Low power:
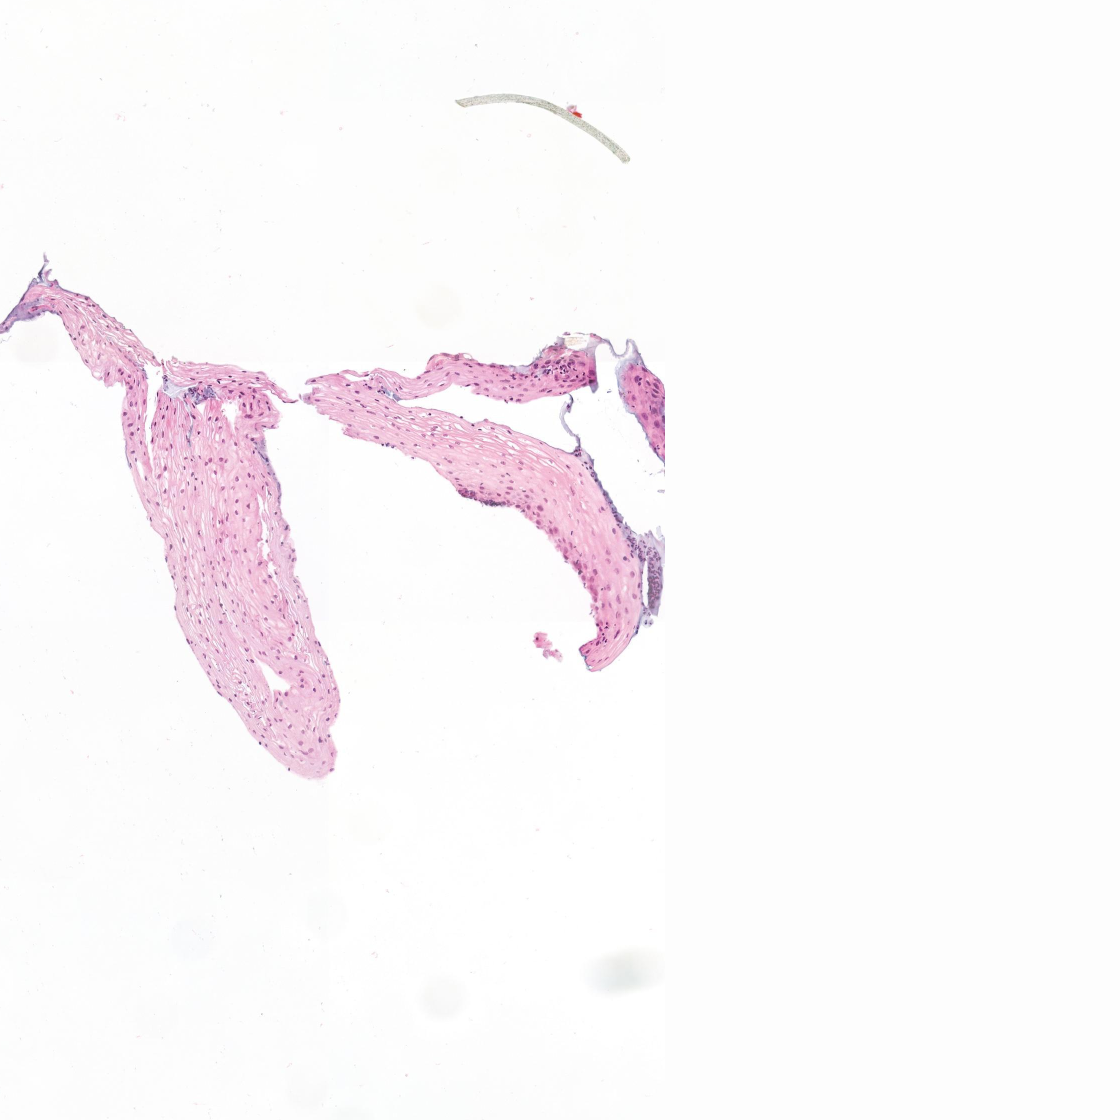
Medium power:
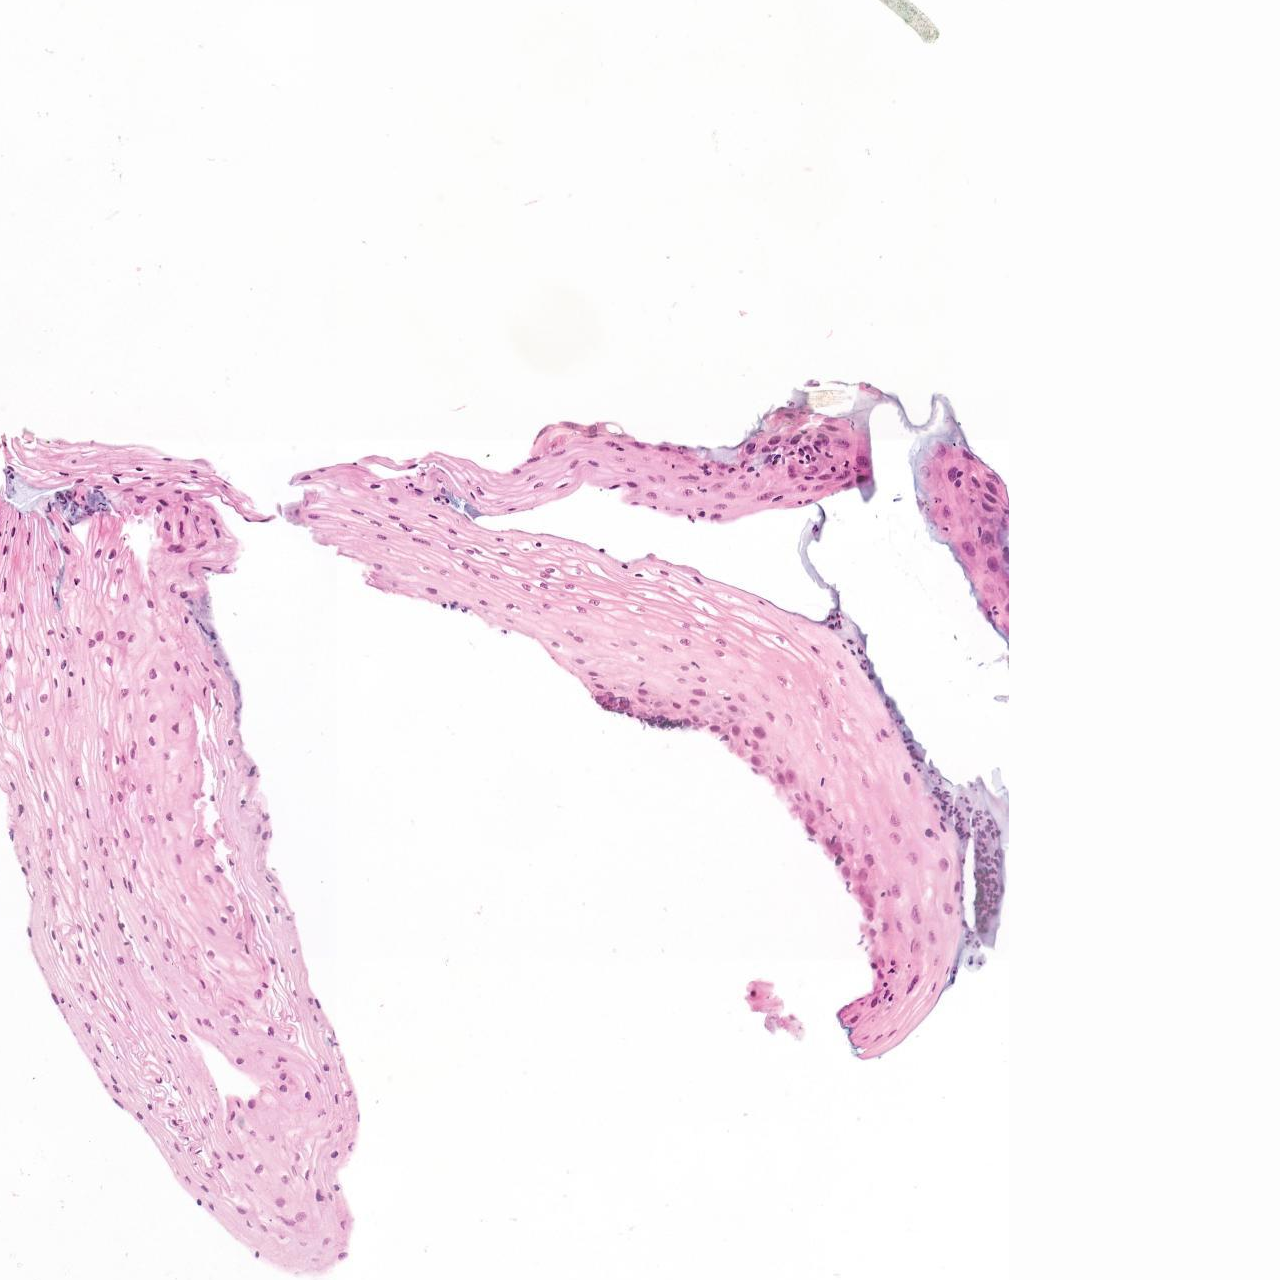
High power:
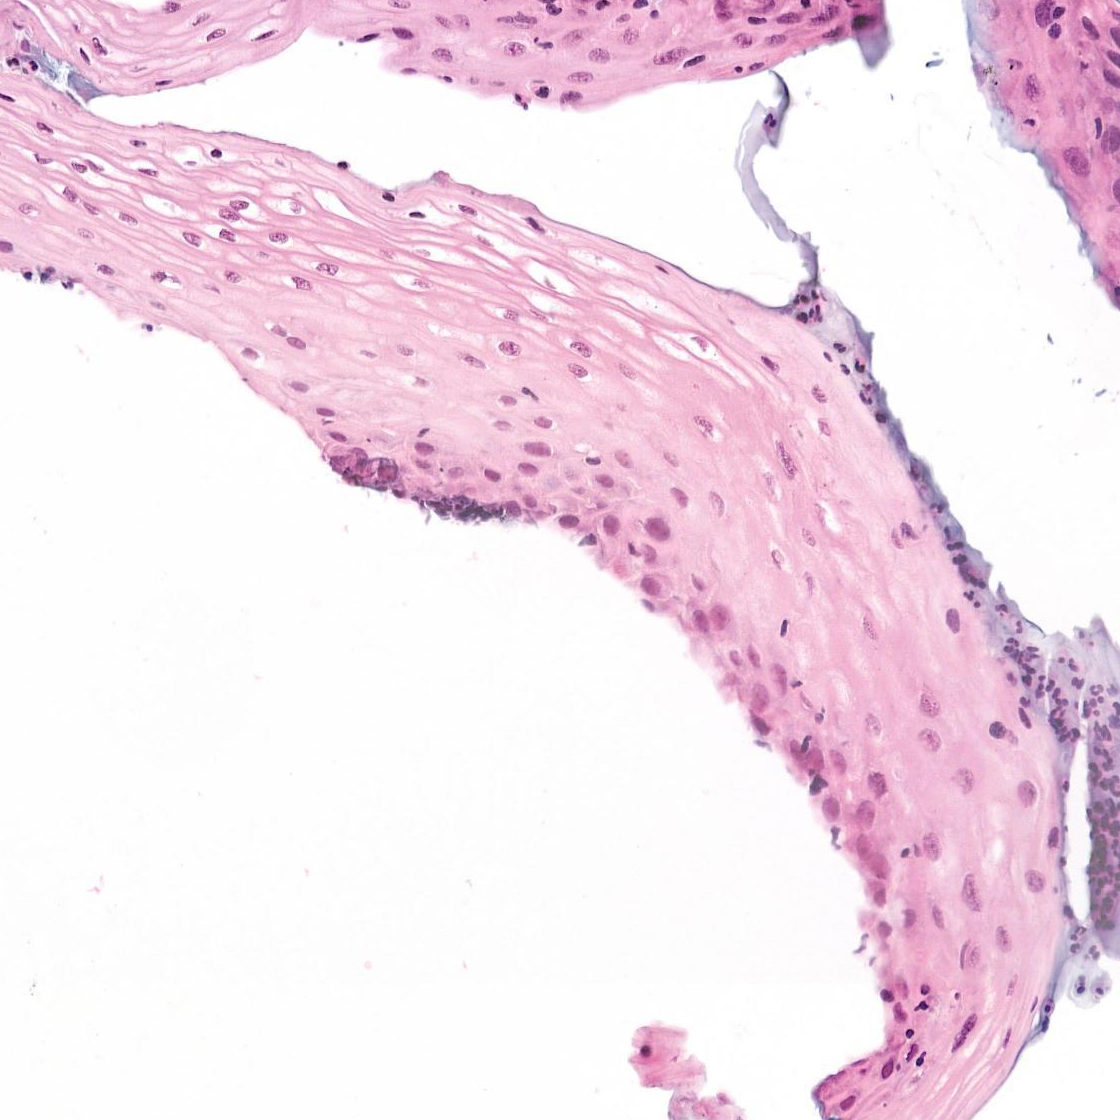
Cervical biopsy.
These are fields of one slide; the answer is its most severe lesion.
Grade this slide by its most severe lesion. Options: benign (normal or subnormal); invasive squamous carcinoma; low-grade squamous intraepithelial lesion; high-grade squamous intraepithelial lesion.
Benign (normal or subnormal).